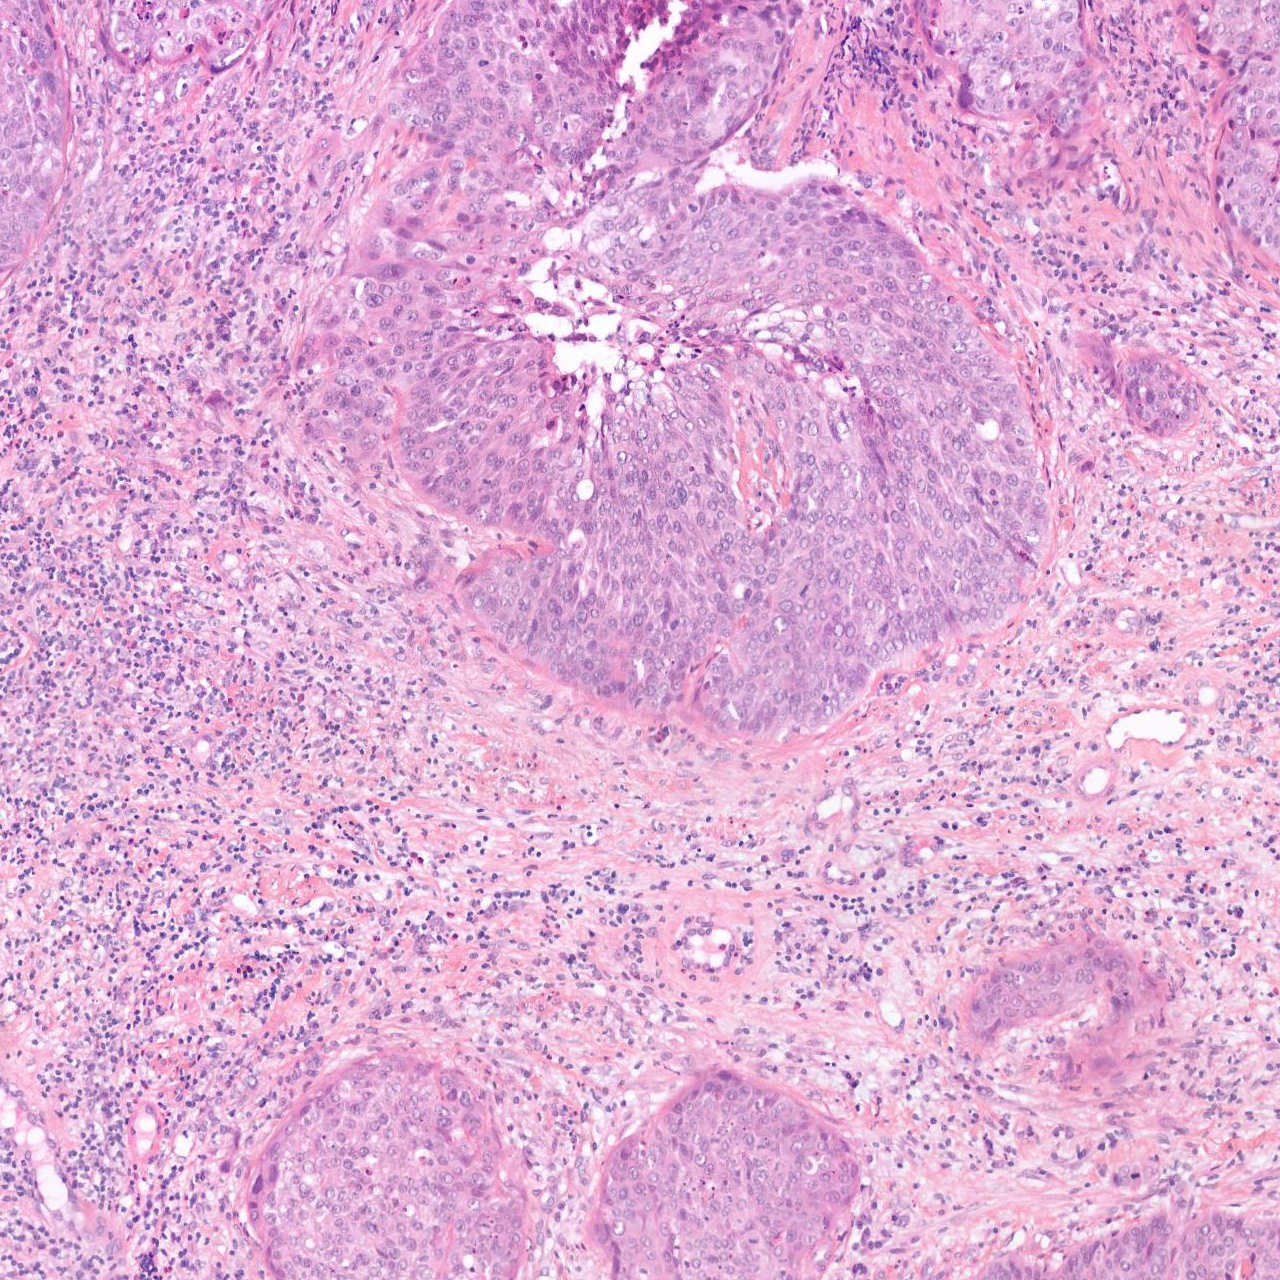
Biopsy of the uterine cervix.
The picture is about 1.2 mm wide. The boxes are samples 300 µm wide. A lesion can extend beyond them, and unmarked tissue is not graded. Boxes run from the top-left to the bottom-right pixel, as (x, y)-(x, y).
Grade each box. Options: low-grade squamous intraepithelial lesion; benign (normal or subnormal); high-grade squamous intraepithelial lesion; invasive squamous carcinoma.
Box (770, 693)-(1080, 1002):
Invasive squamous carcinoma.